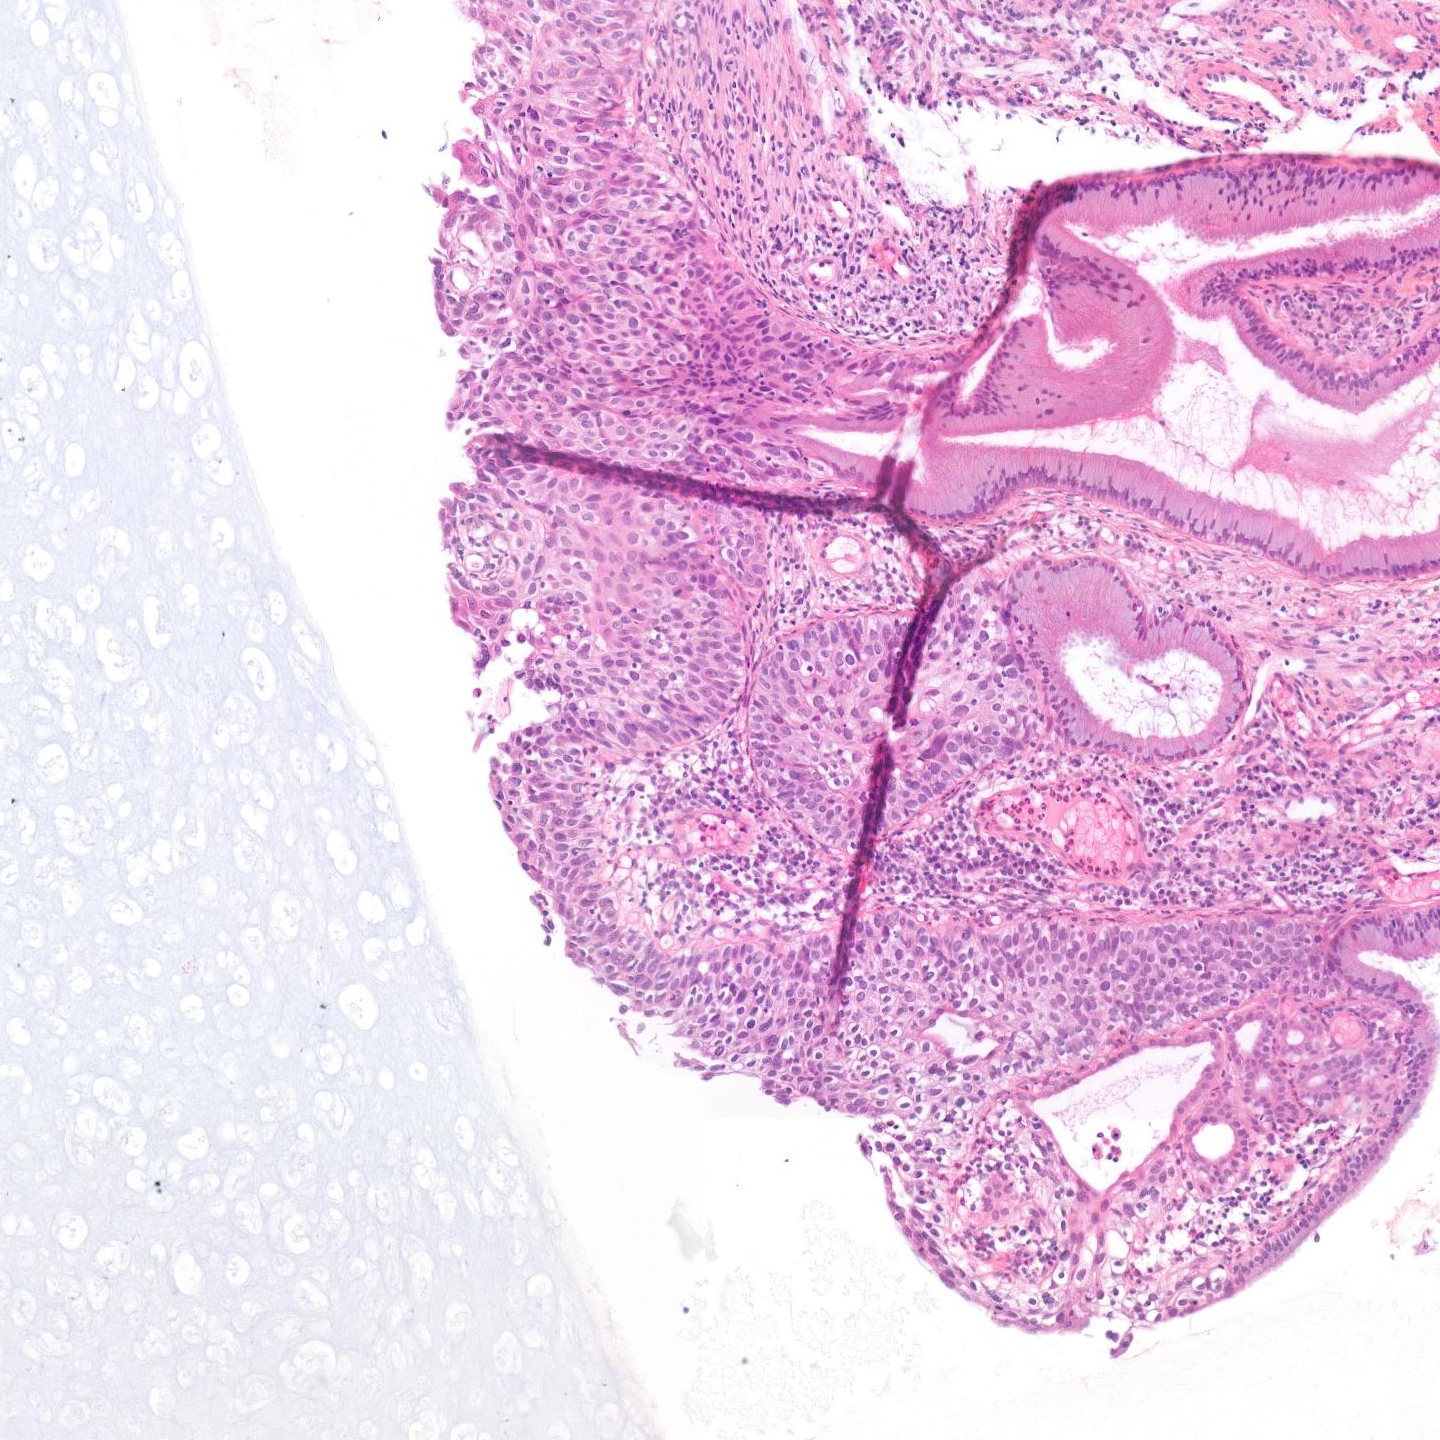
Cervical biopsy.
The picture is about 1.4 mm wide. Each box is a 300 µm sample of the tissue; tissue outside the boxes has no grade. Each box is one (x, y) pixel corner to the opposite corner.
HSIL (high-grade squamous intraepithelial lesion): (398, 114) to (708, 423); (438, 722) to (748, 1031)